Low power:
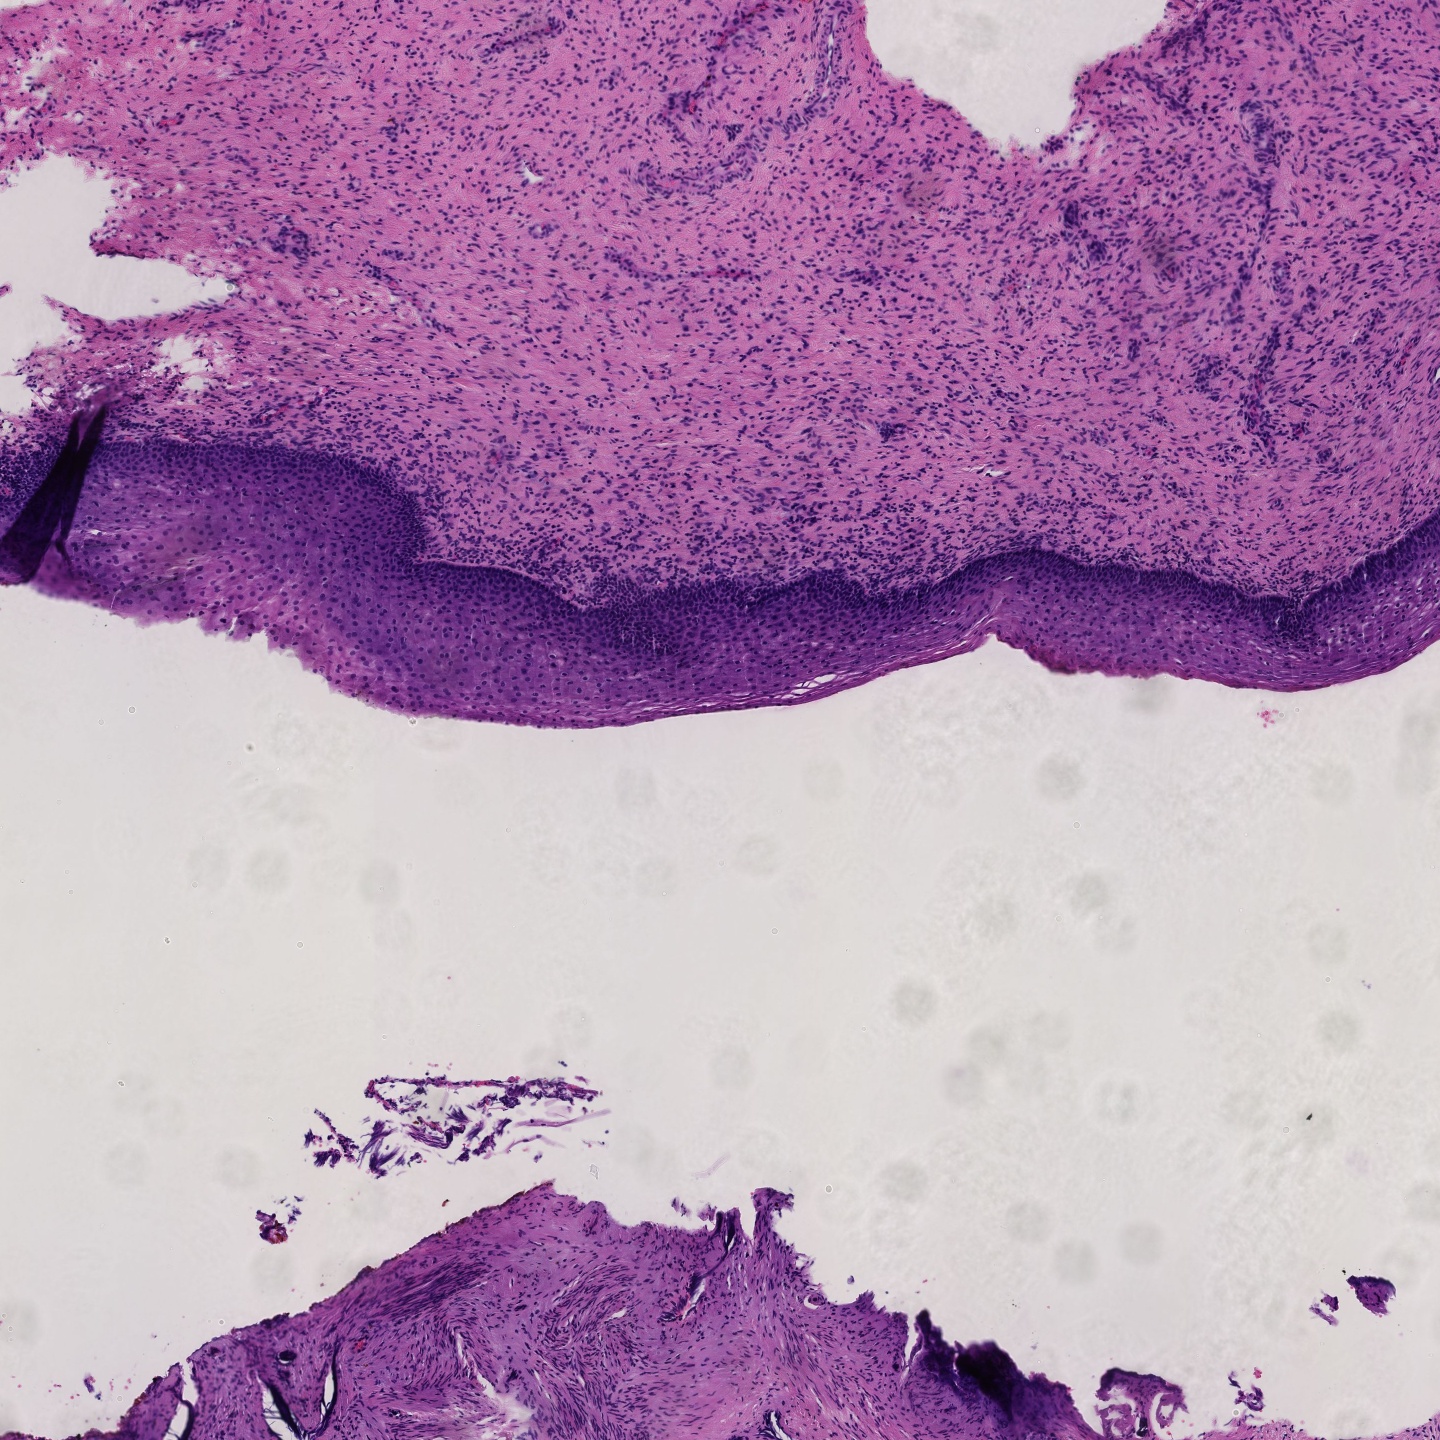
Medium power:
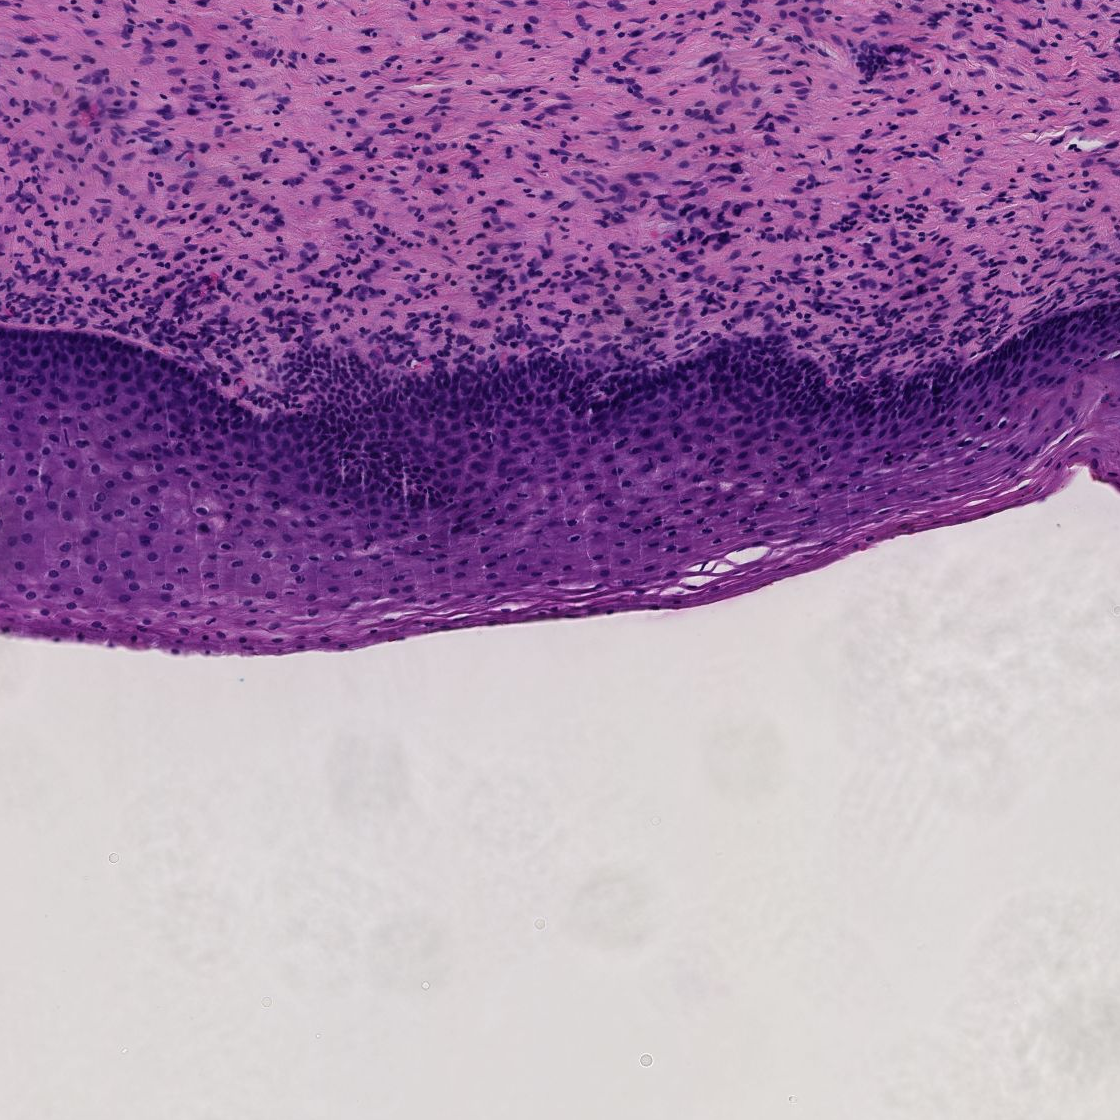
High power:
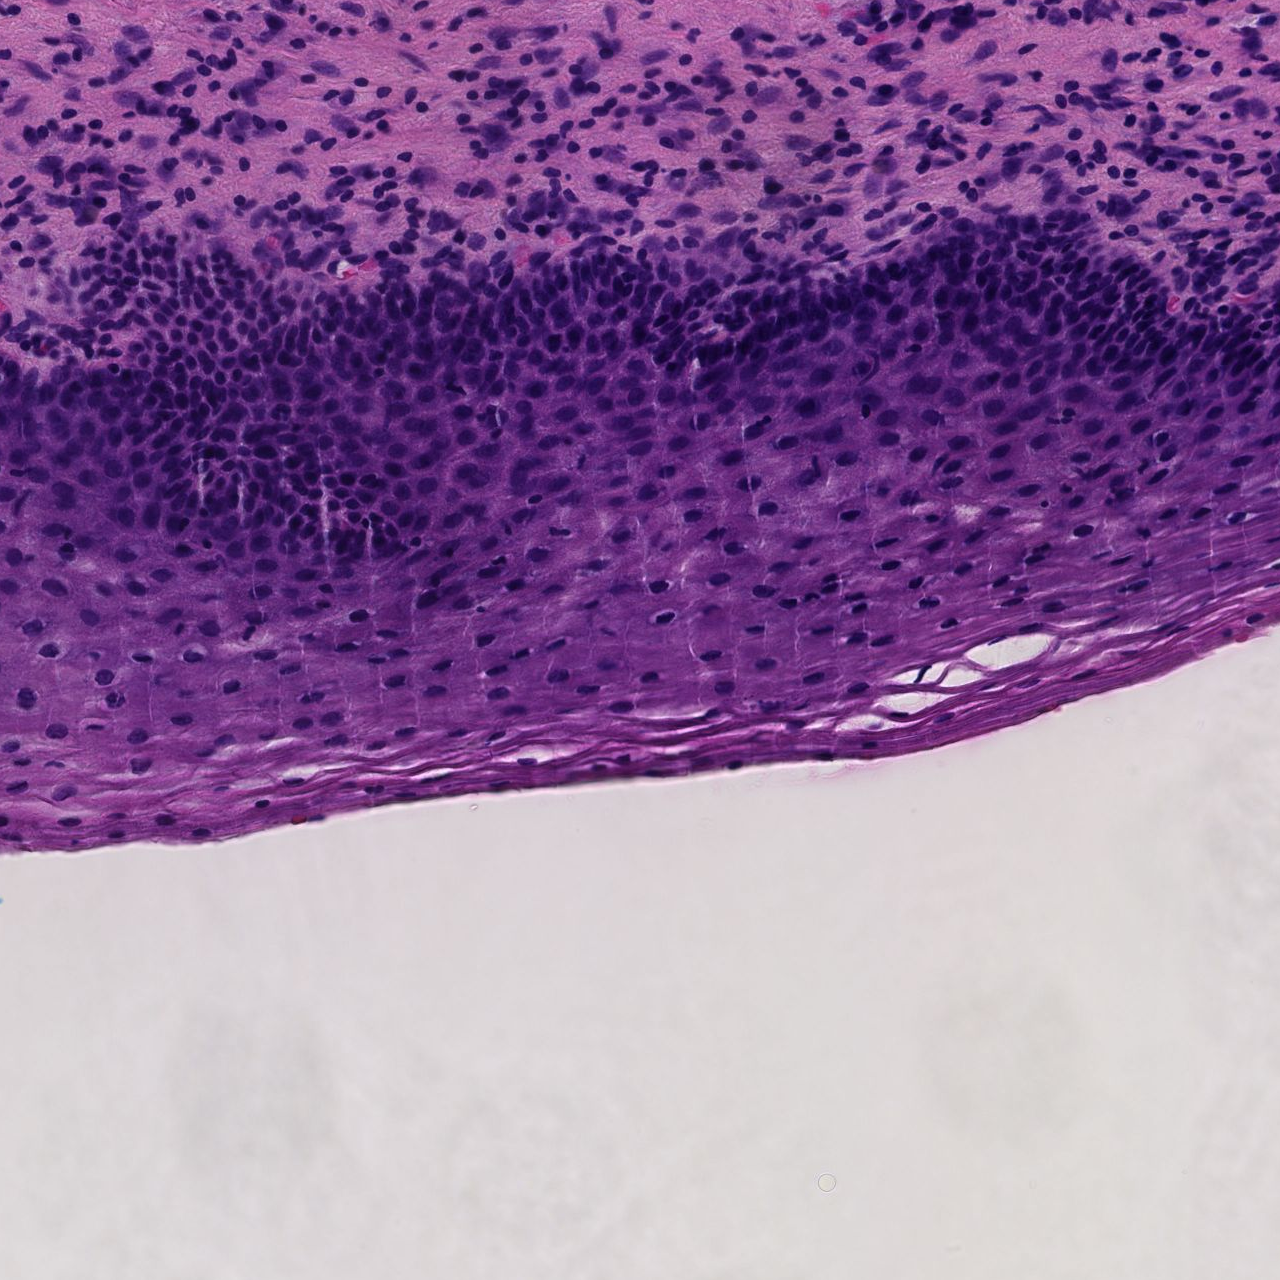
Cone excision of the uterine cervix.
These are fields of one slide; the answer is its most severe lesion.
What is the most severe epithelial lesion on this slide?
Most severe finding on the slide: benign (normal or subnormal).